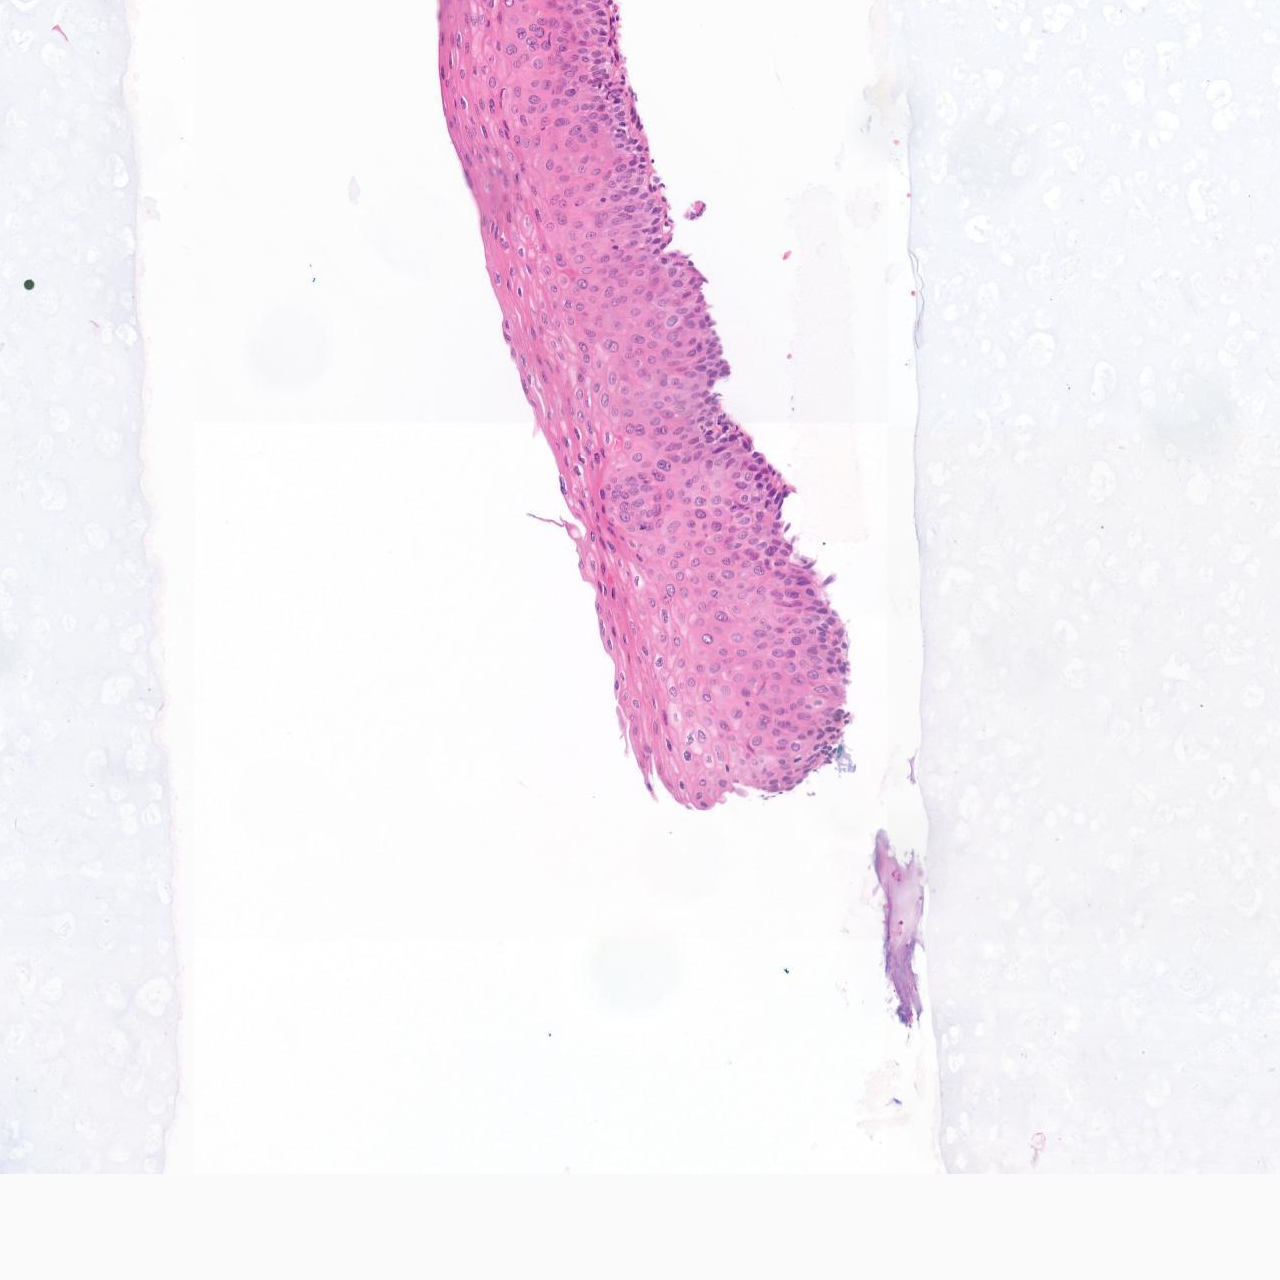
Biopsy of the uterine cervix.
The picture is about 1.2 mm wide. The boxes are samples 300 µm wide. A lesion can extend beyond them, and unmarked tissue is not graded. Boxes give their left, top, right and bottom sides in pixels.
LSIL (low-grade squamous intraepithelial lesion): left=446, top=222, right=756, bottom=531; left=522, top=502, right=832, bottom=811